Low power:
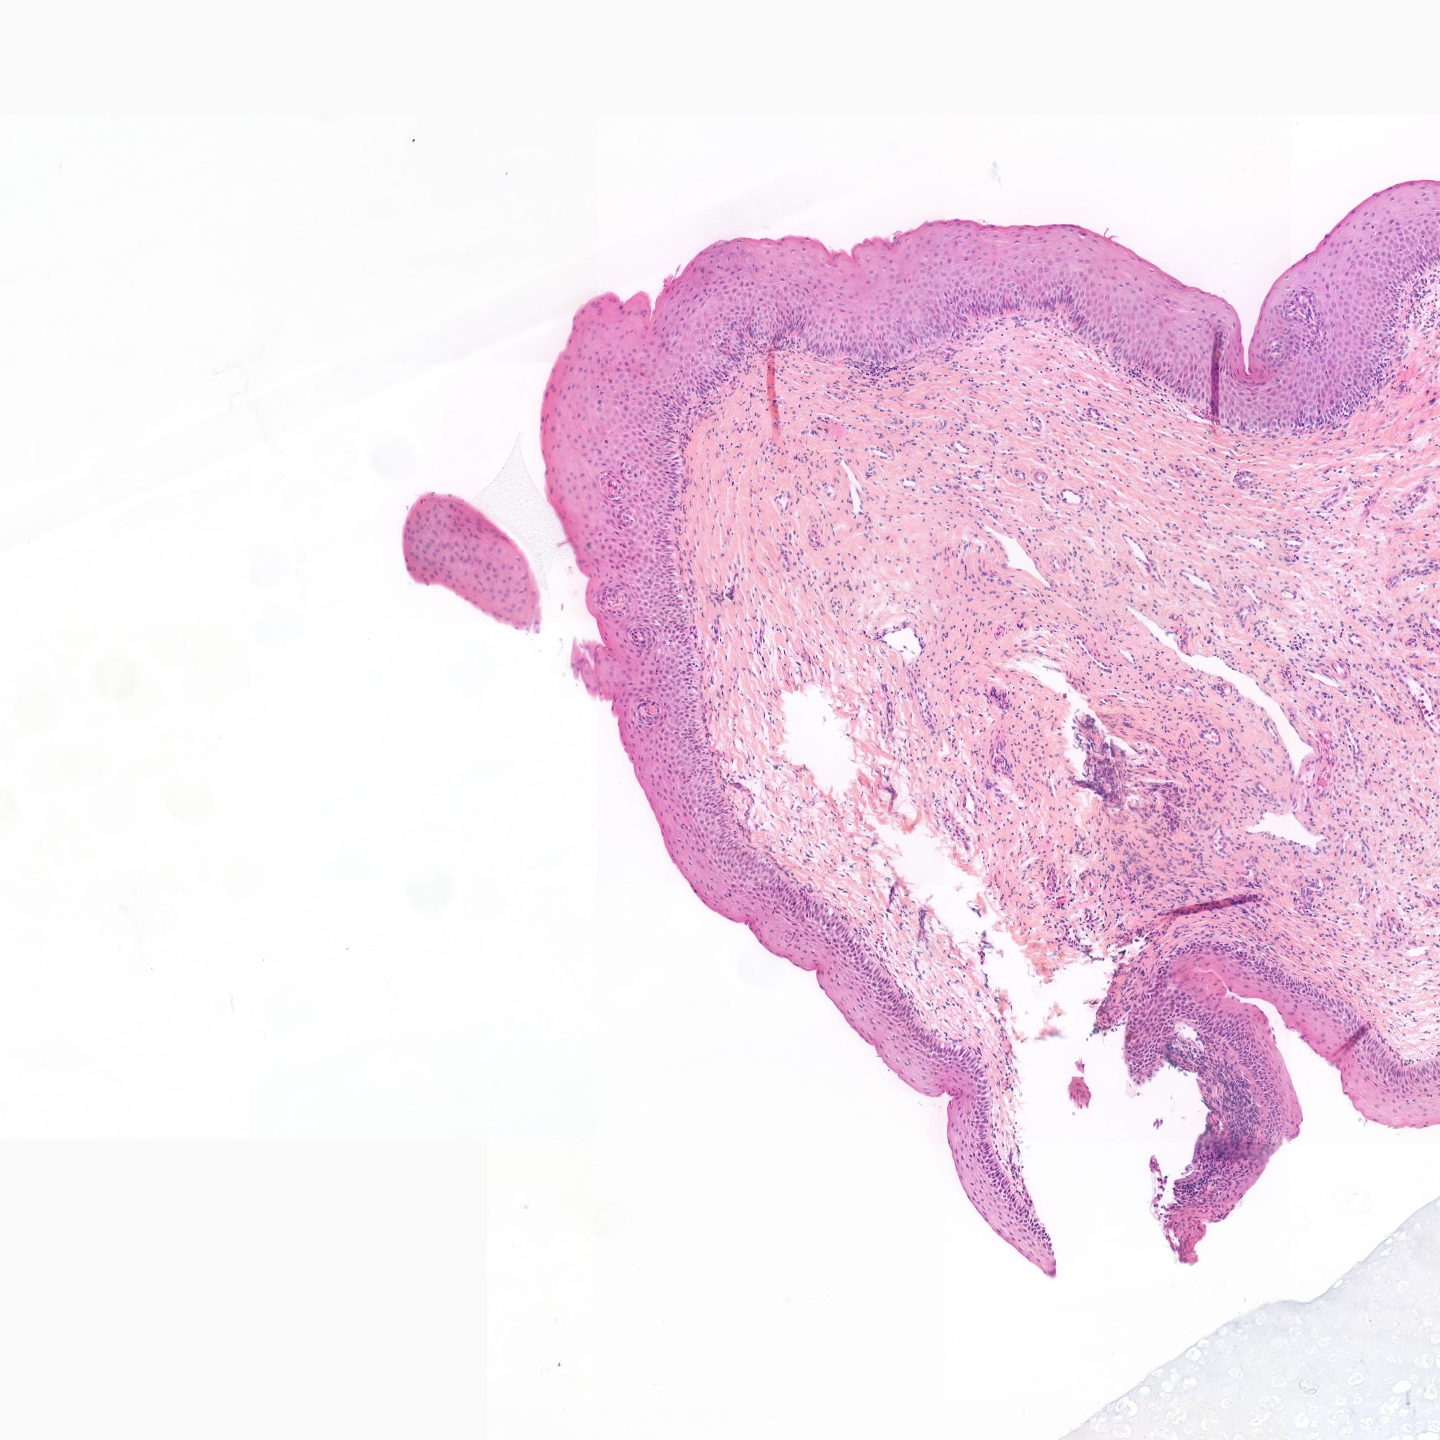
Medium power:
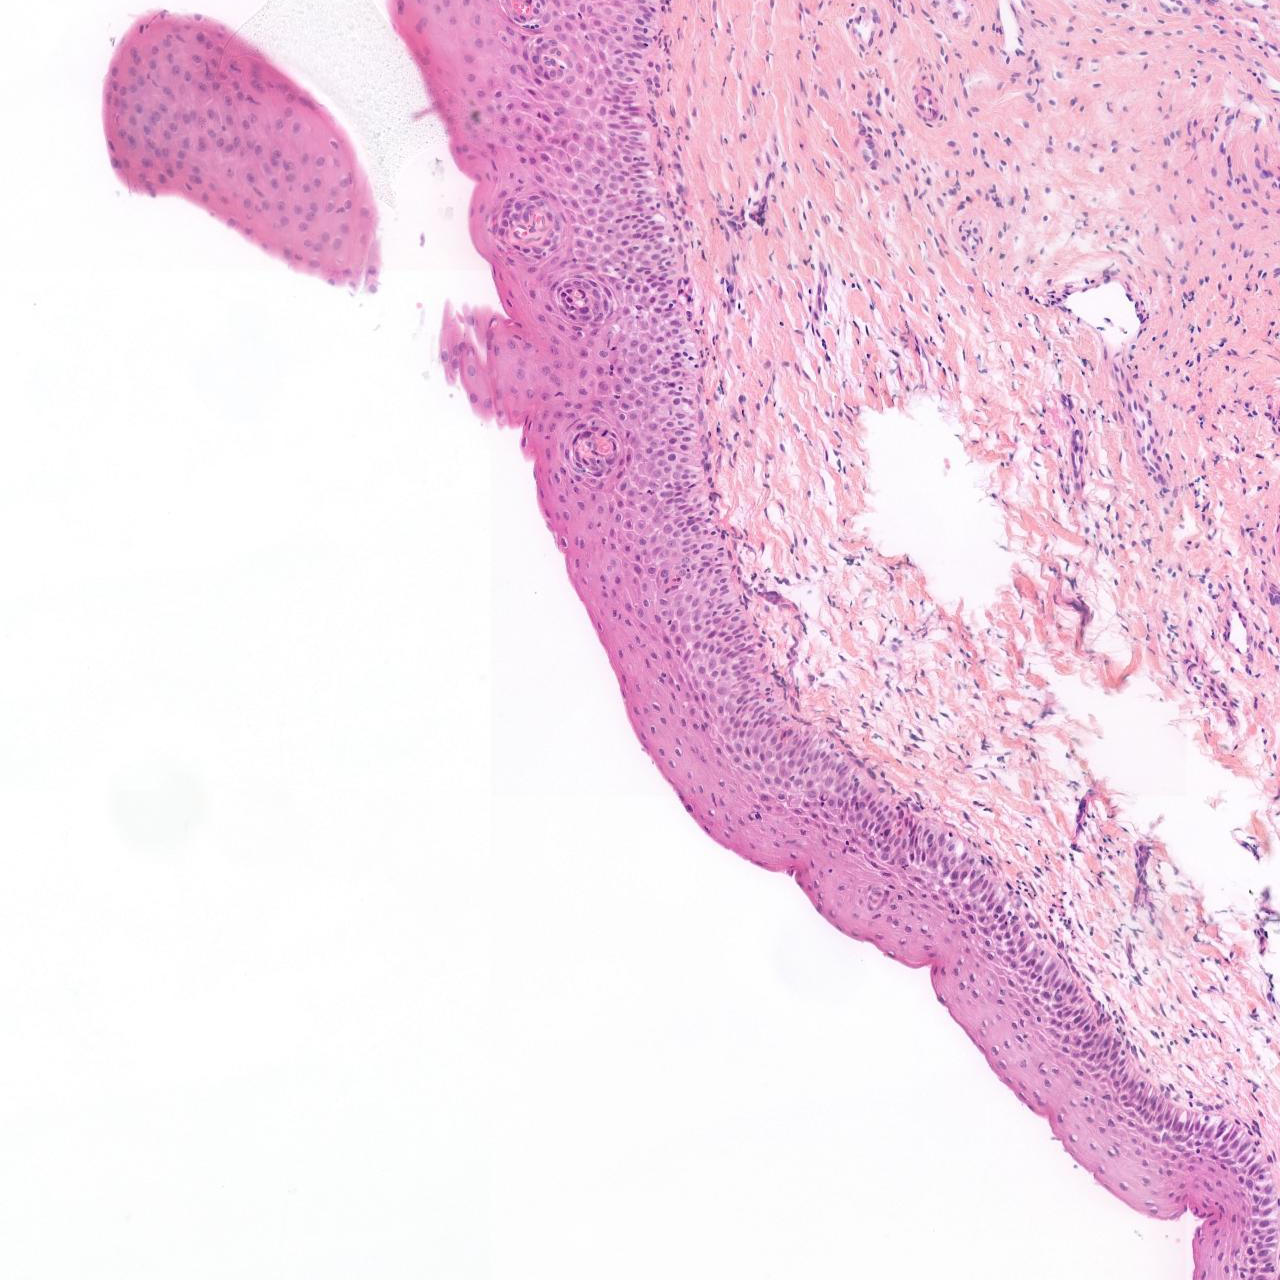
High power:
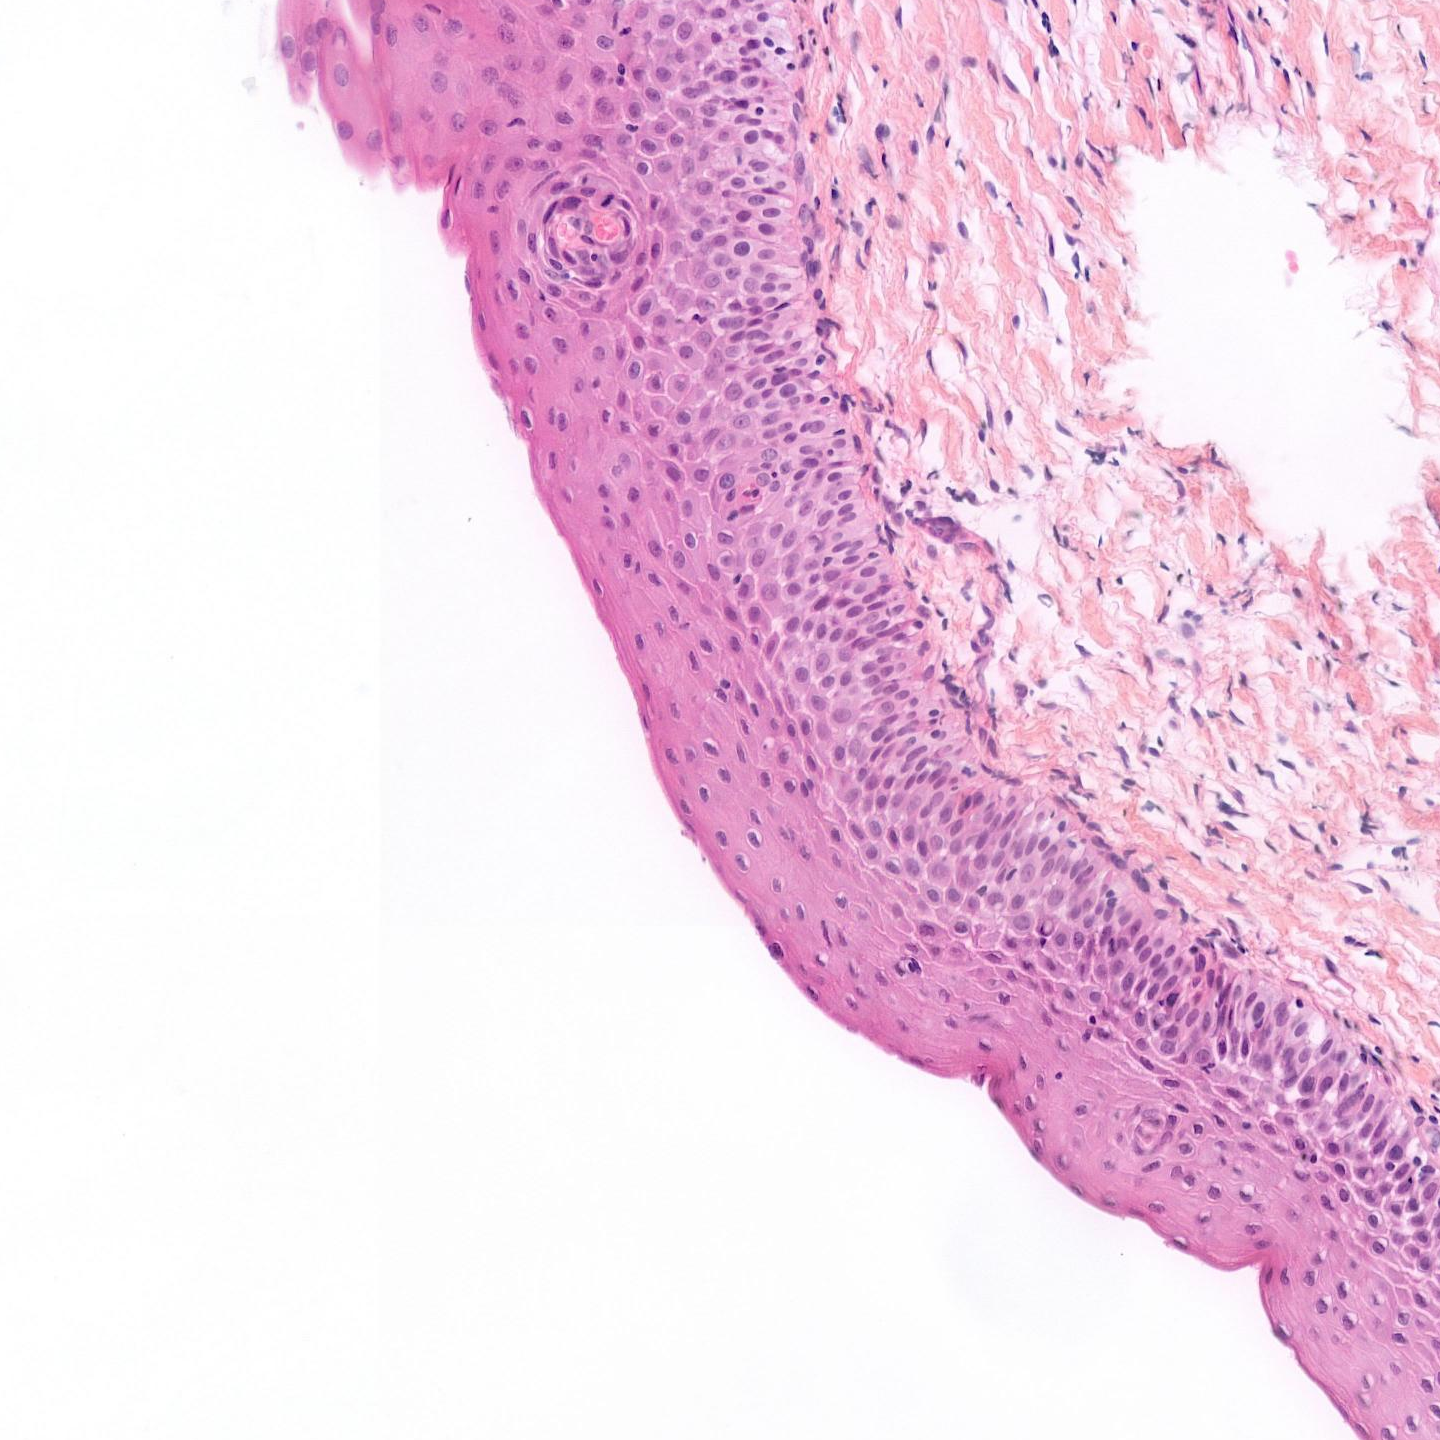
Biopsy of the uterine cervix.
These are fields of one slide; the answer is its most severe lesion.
Most severe finding on the slide: benign (normal or subnormal).